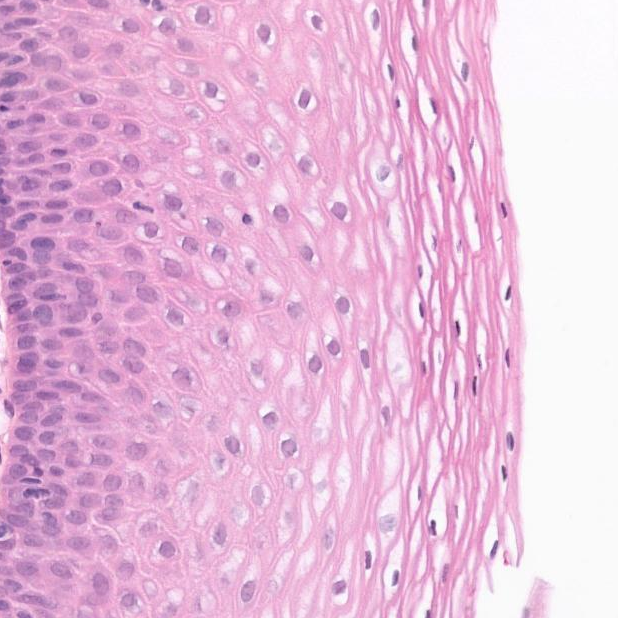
Cervical biopsy.
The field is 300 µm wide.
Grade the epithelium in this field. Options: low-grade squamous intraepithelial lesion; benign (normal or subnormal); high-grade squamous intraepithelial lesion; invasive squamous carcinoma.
Benign (normal or subnormal).